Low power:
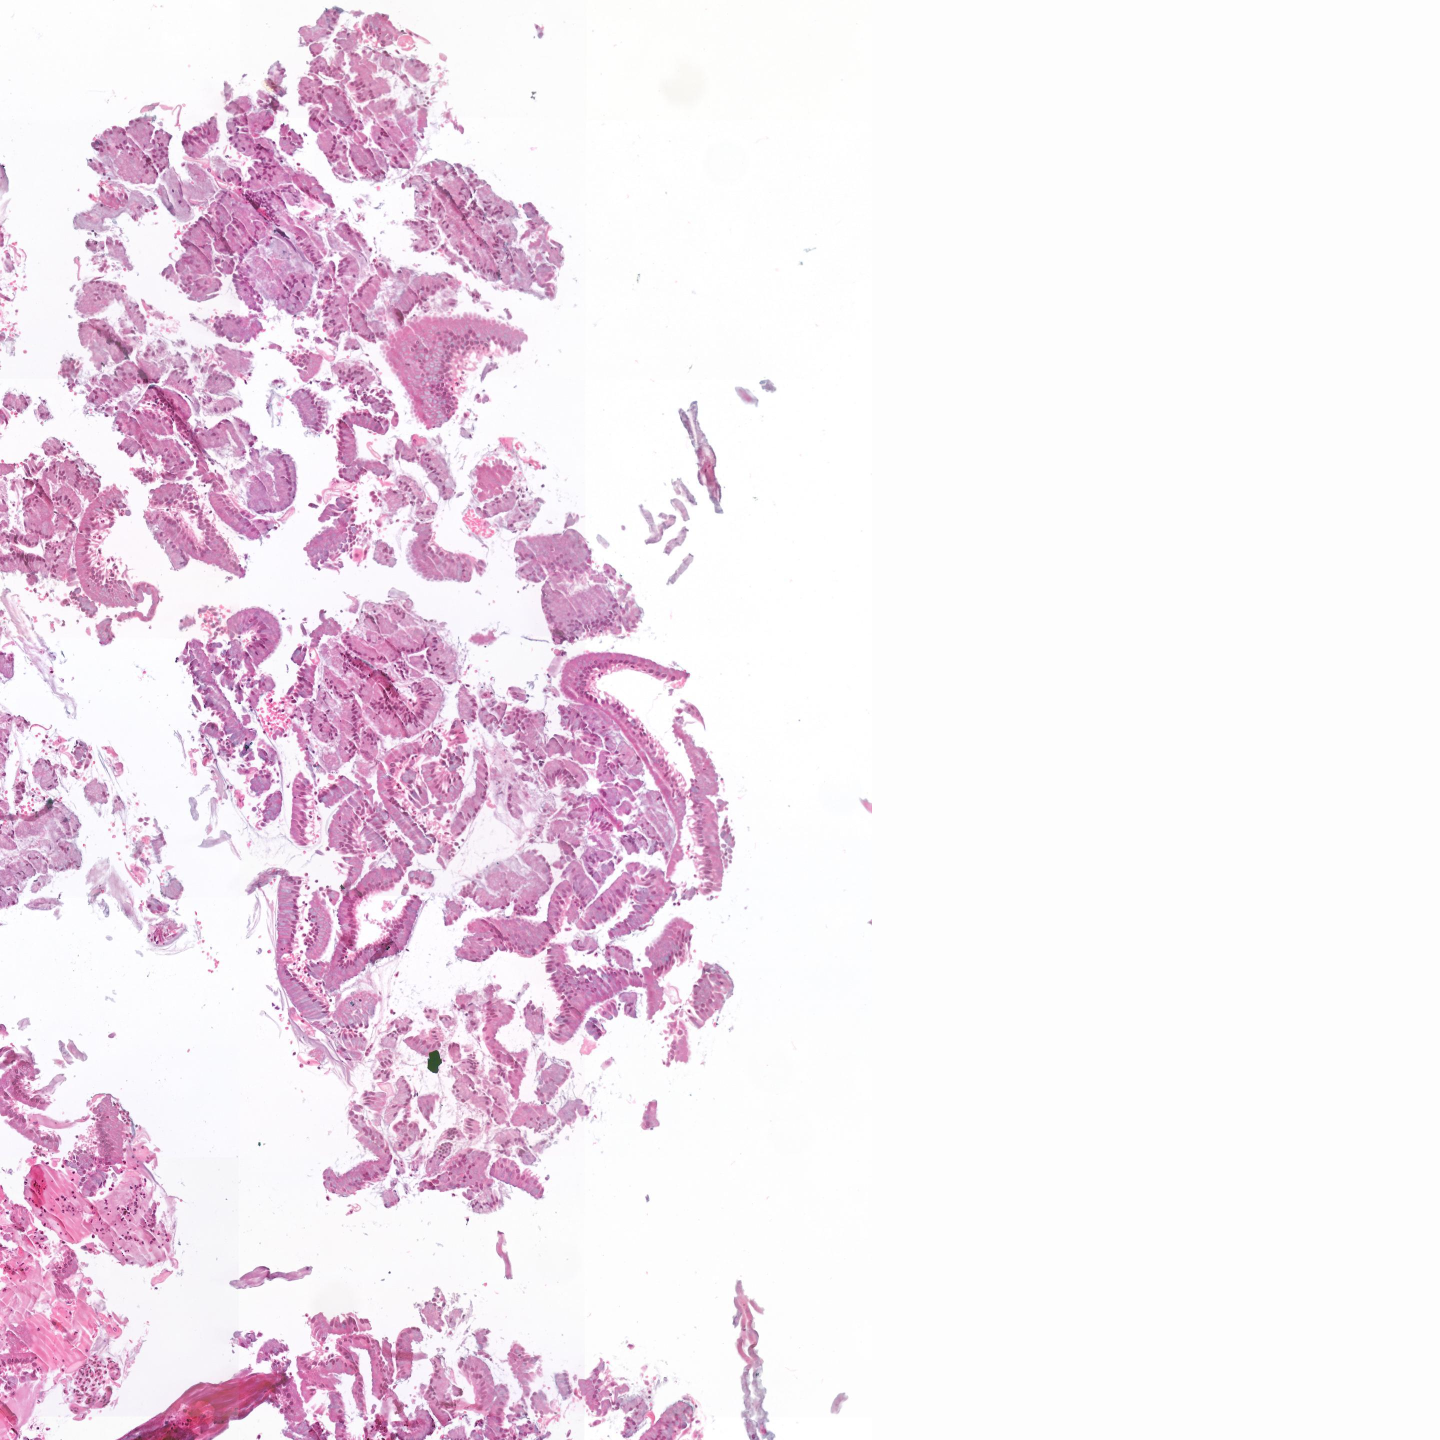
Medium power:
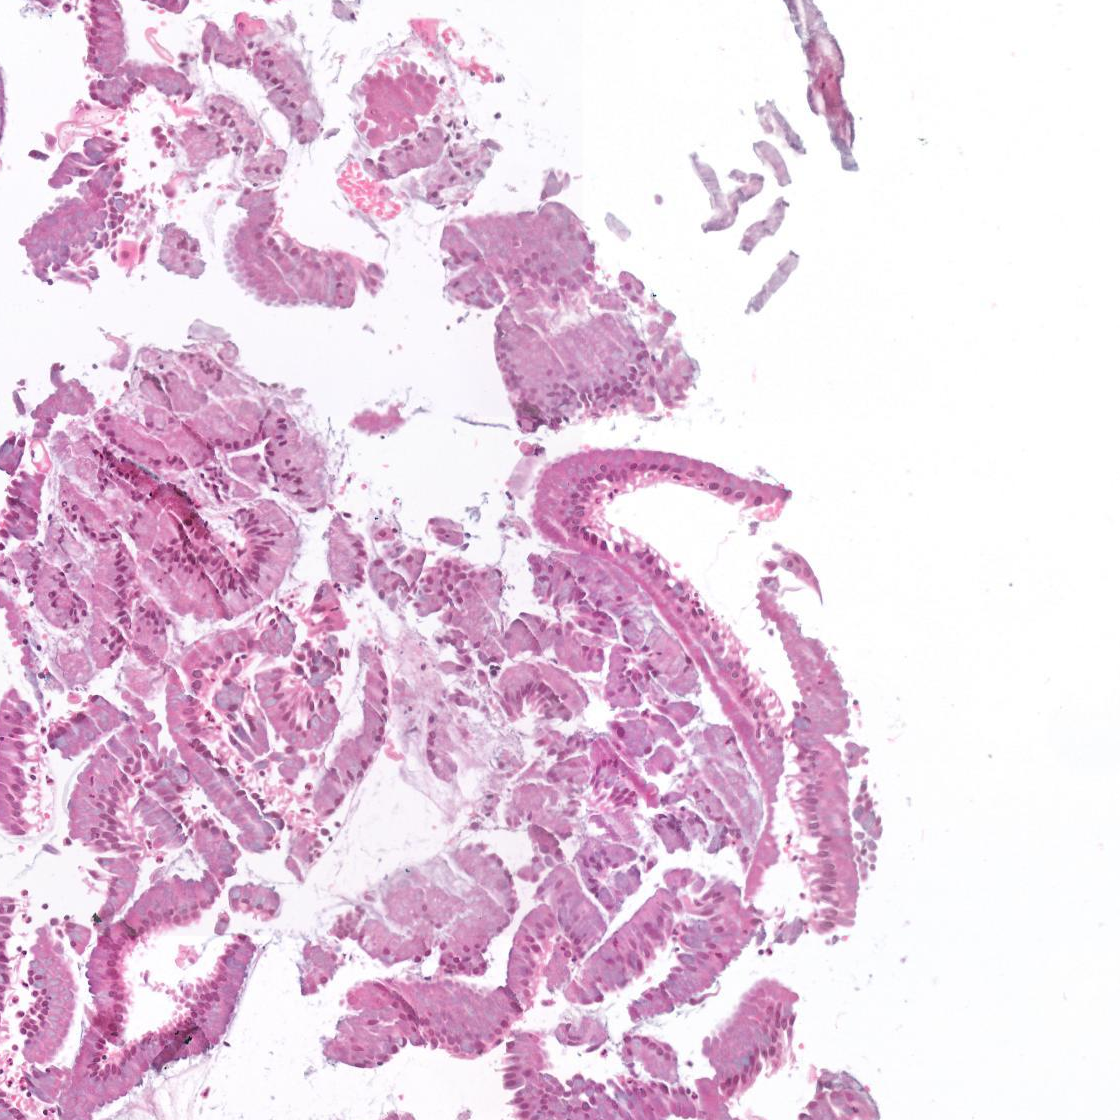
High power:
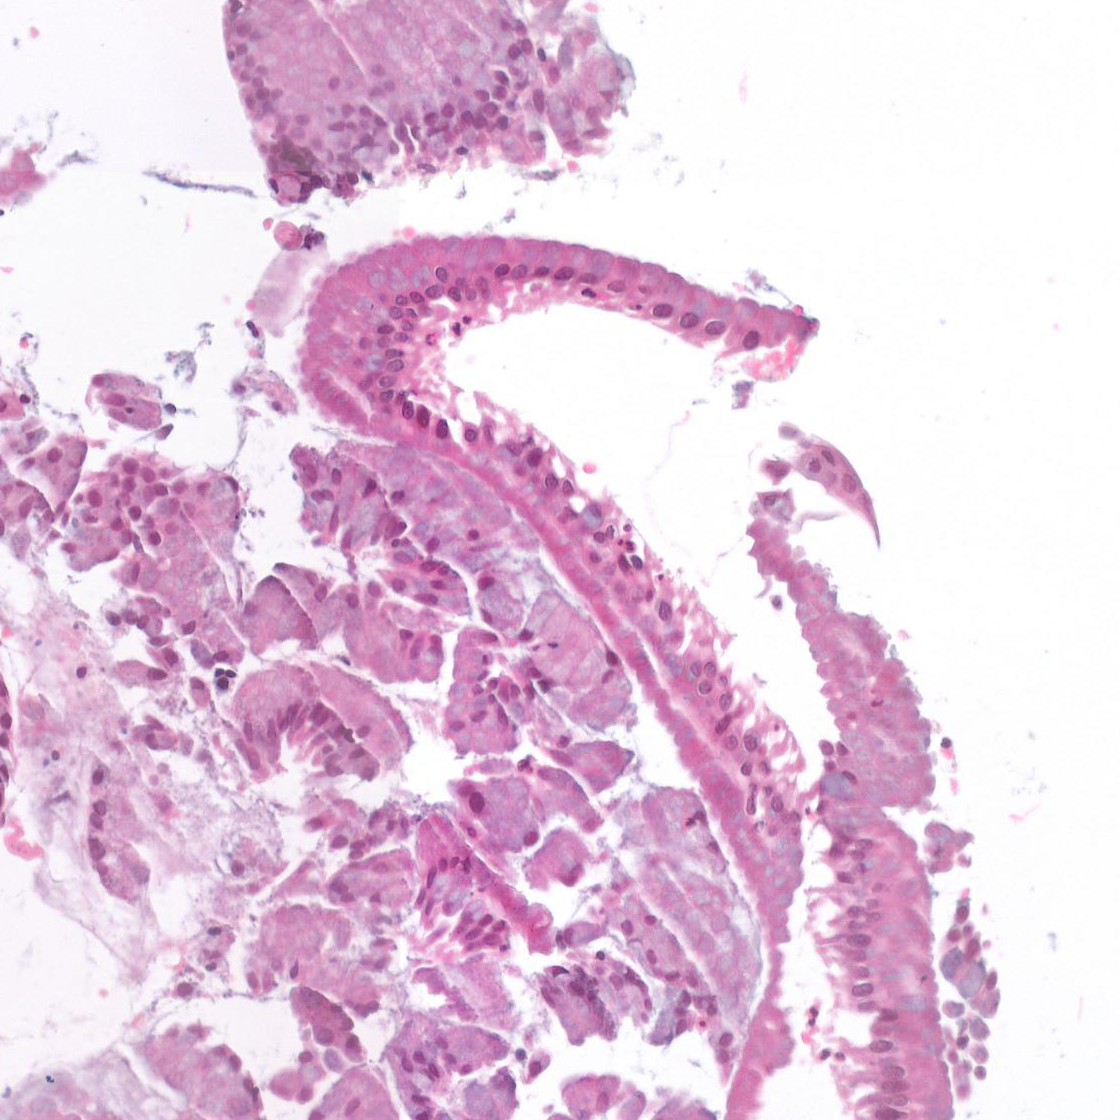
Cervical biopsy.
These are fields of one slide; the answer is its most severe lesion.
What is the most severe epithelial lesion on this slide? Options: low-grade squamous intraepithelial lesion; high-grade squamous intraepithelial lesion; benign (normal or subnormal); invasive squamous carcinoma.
Benign (normal or subnormal).